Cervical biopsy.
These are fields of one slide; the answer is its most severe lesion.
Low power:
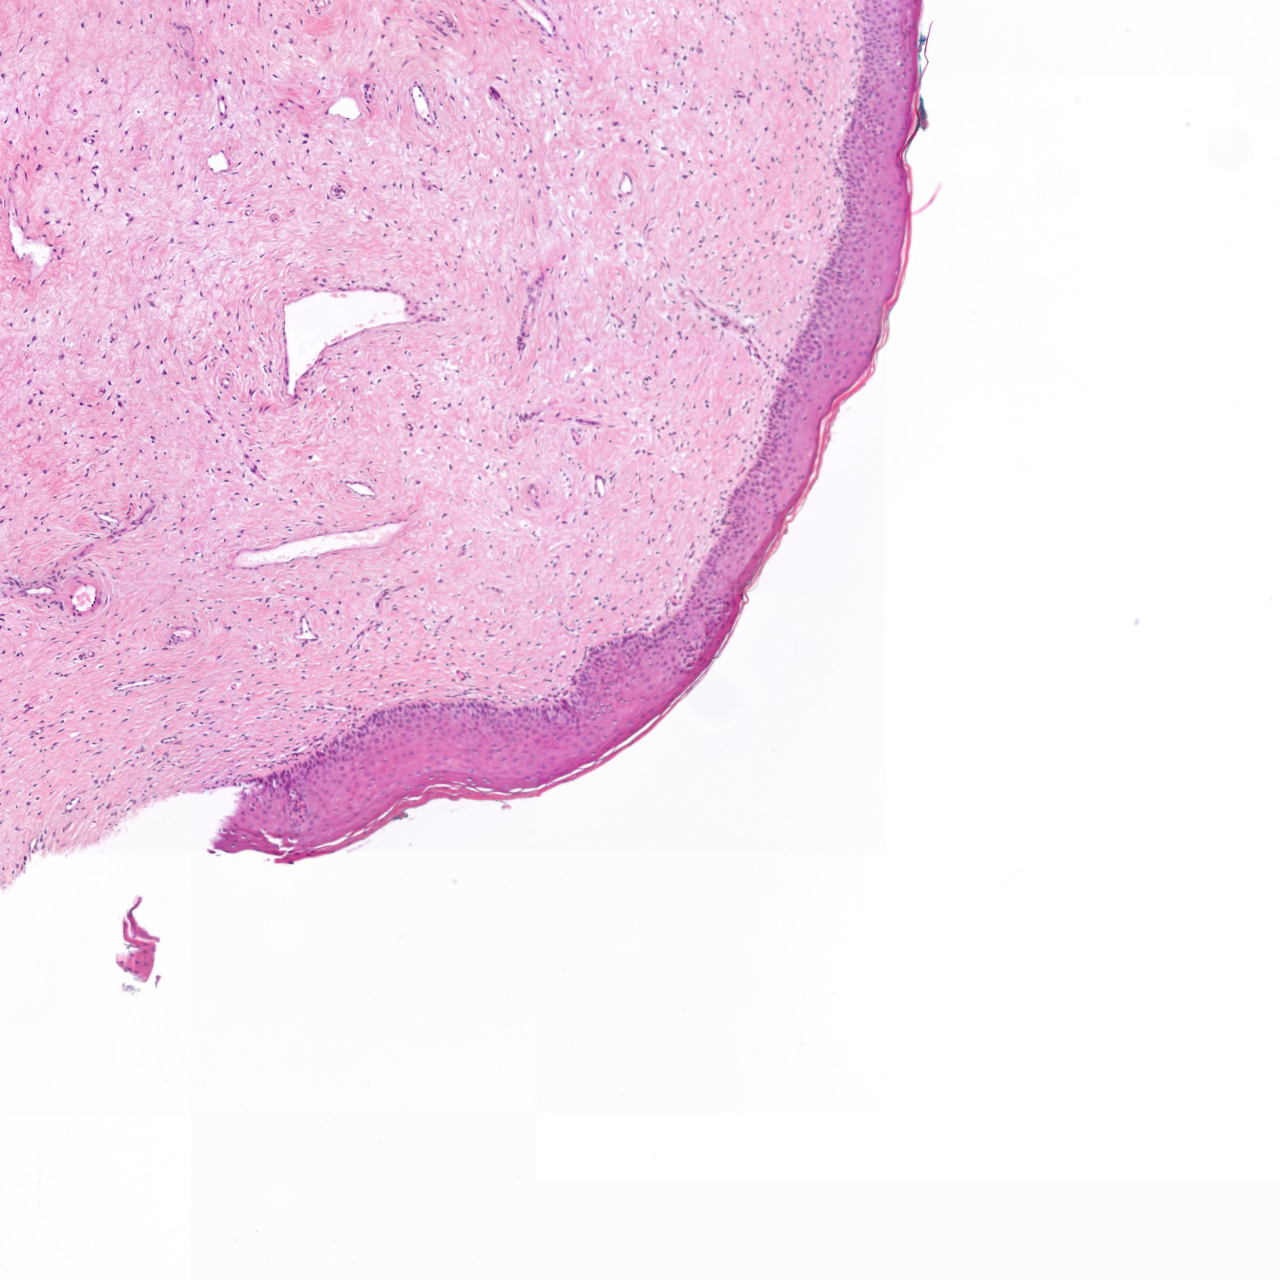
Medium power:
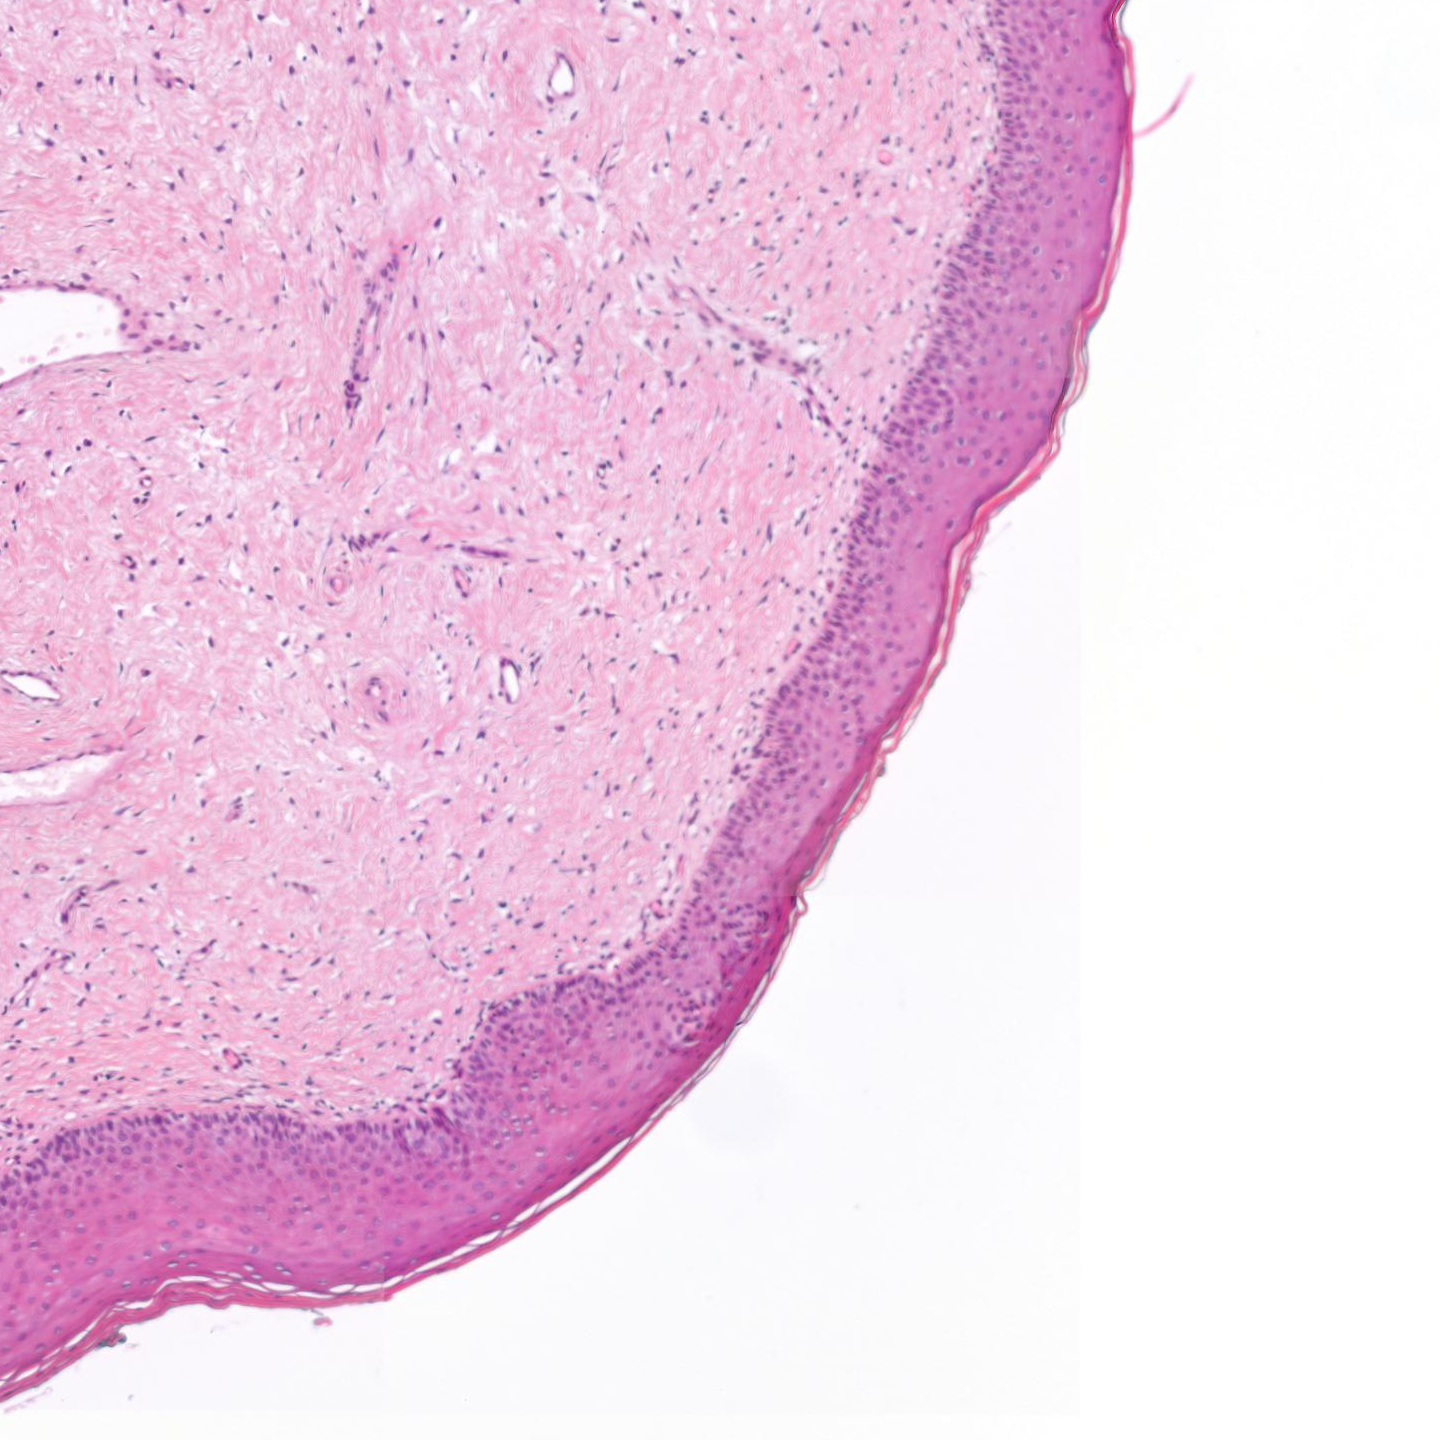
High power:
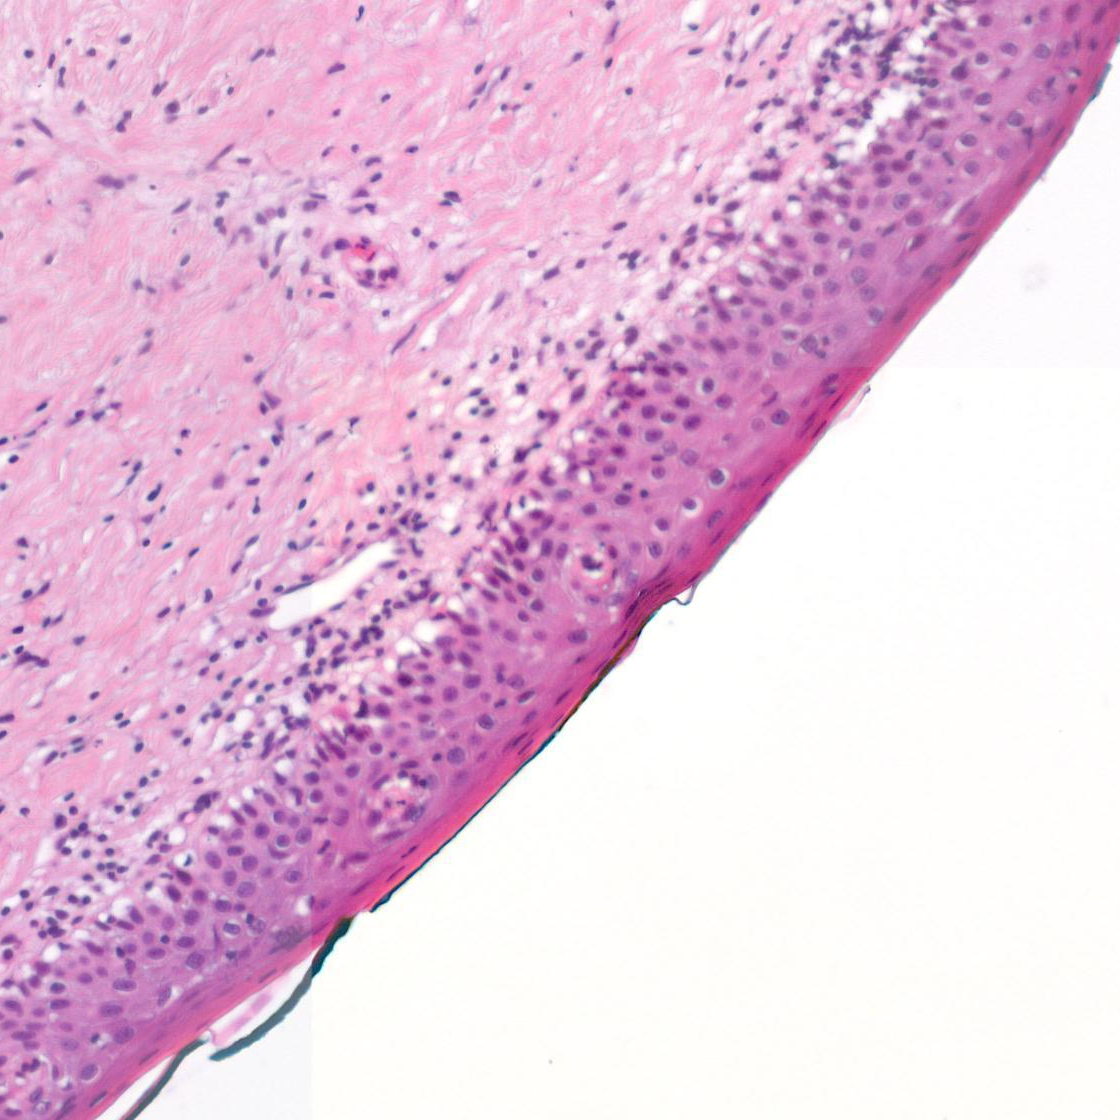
Most severe finding on the slide: benign (normal or subnormal).